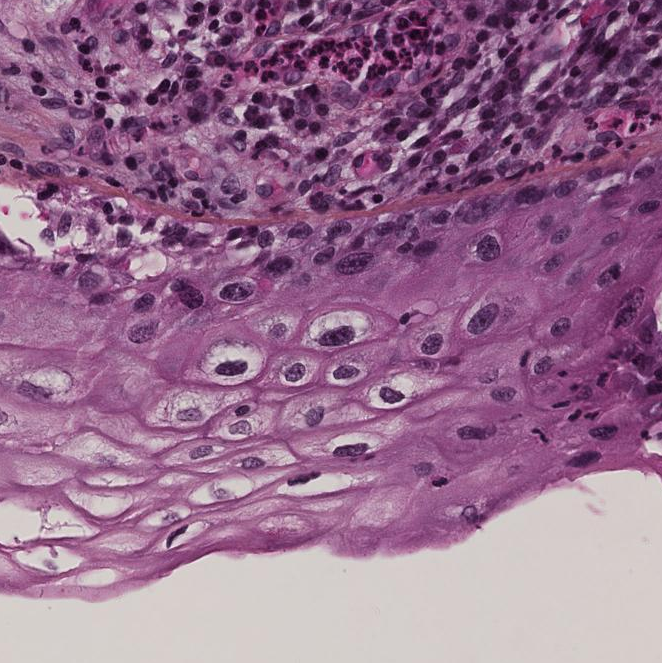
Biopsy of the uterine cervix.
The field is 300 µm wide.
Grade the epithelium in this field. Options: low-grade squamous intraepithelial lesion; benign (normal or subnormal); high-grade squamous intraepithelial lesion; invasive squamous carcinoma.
Low-grade squamous intraepithelial lesion.